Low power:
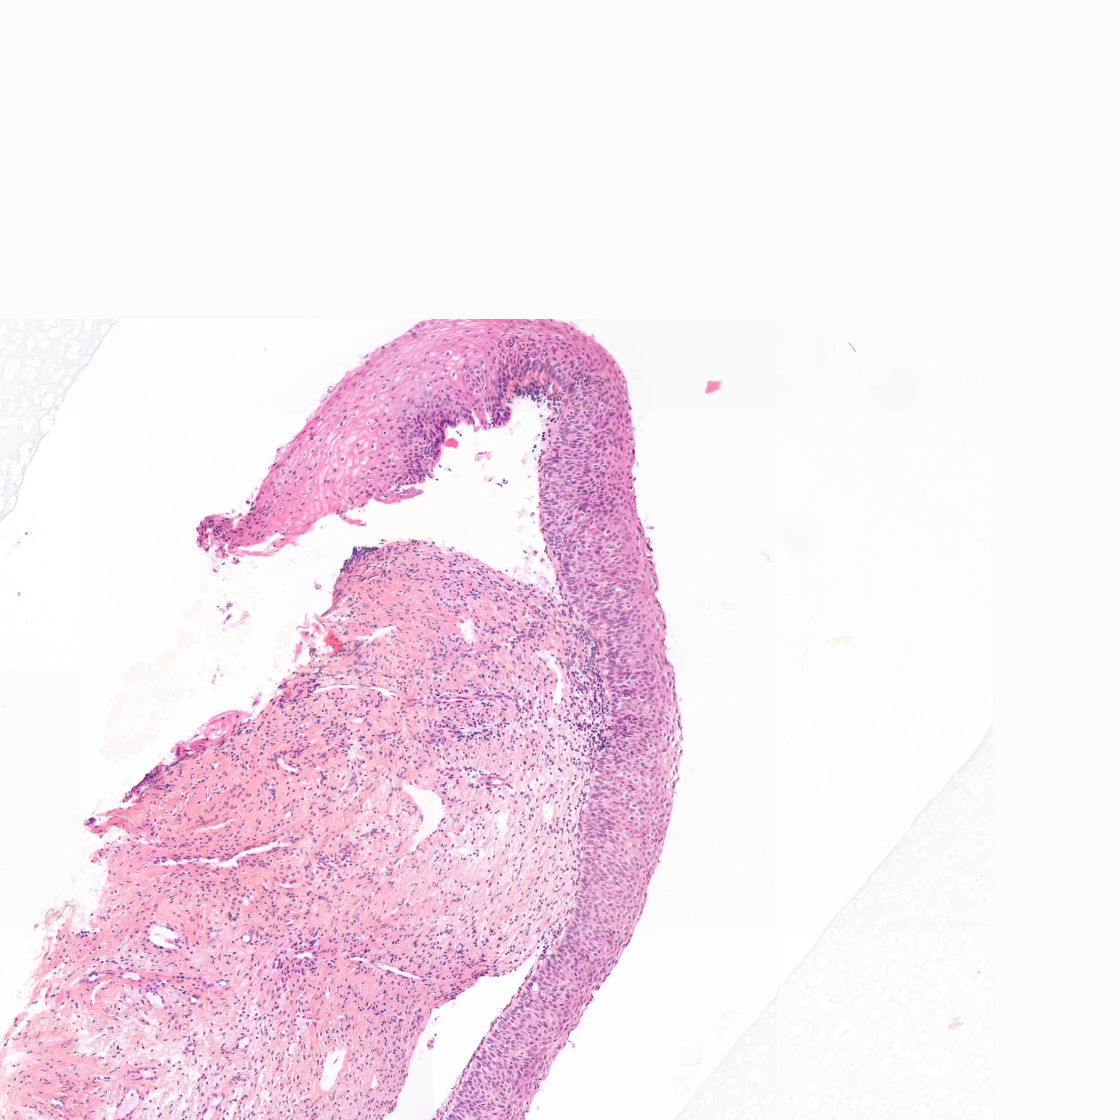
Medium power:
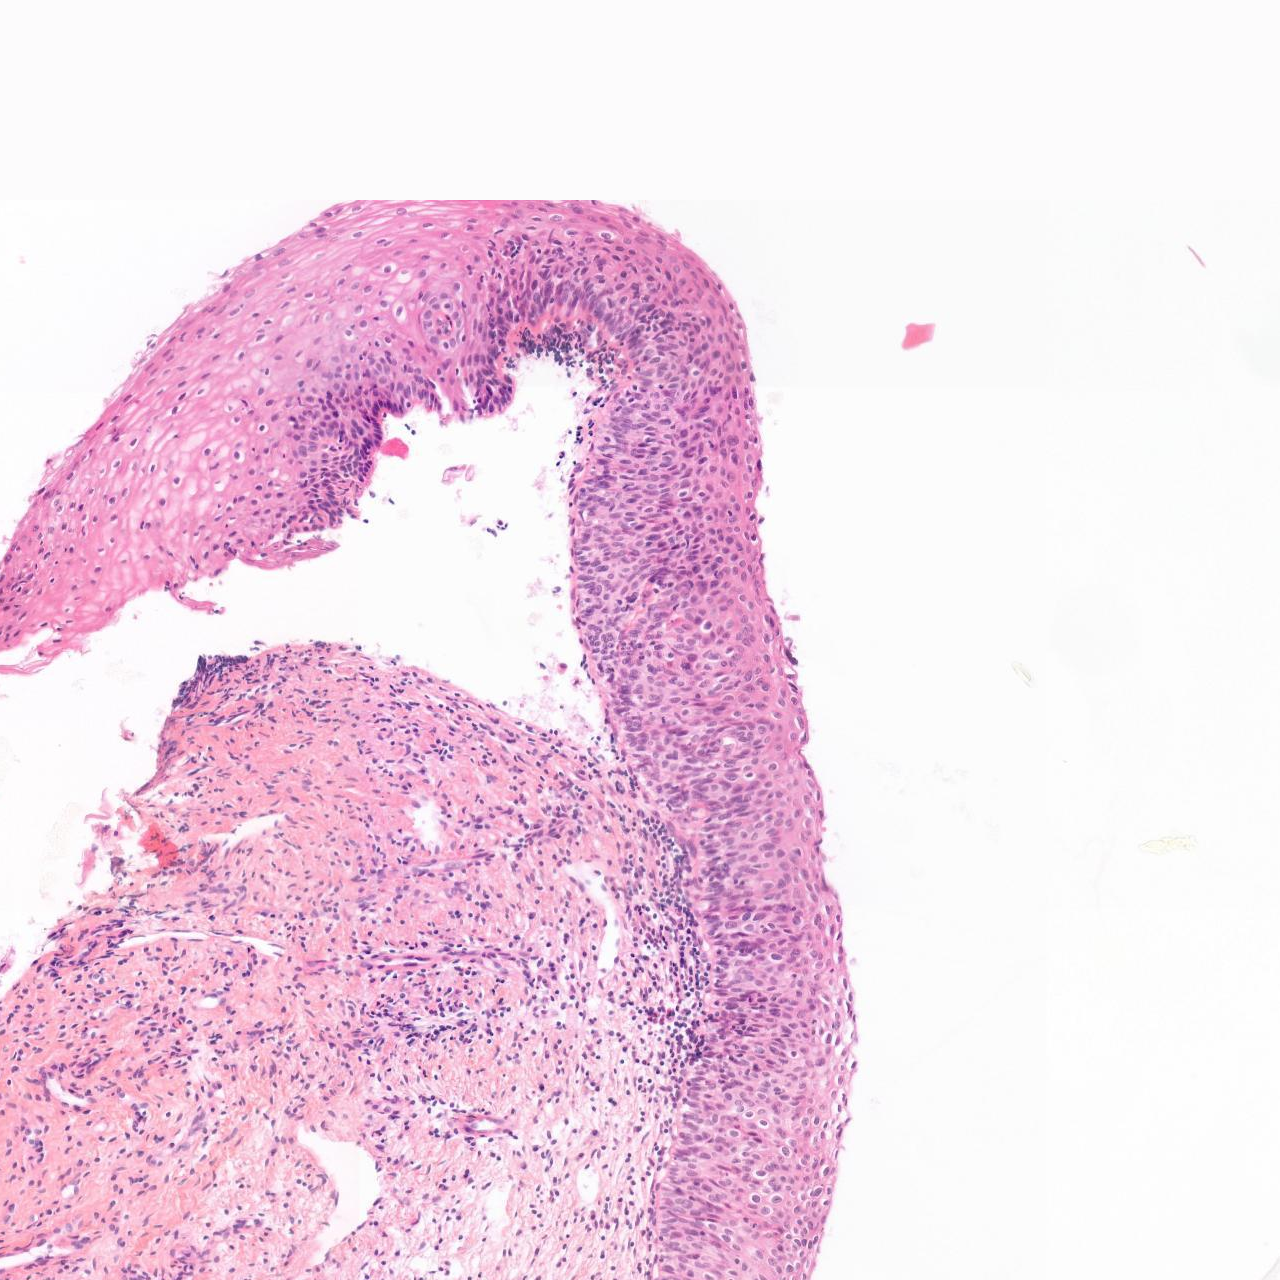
Biopsy of the uterine cervix.
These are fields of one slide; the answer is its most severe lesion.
High-grade squamous intraepithelial lesion.